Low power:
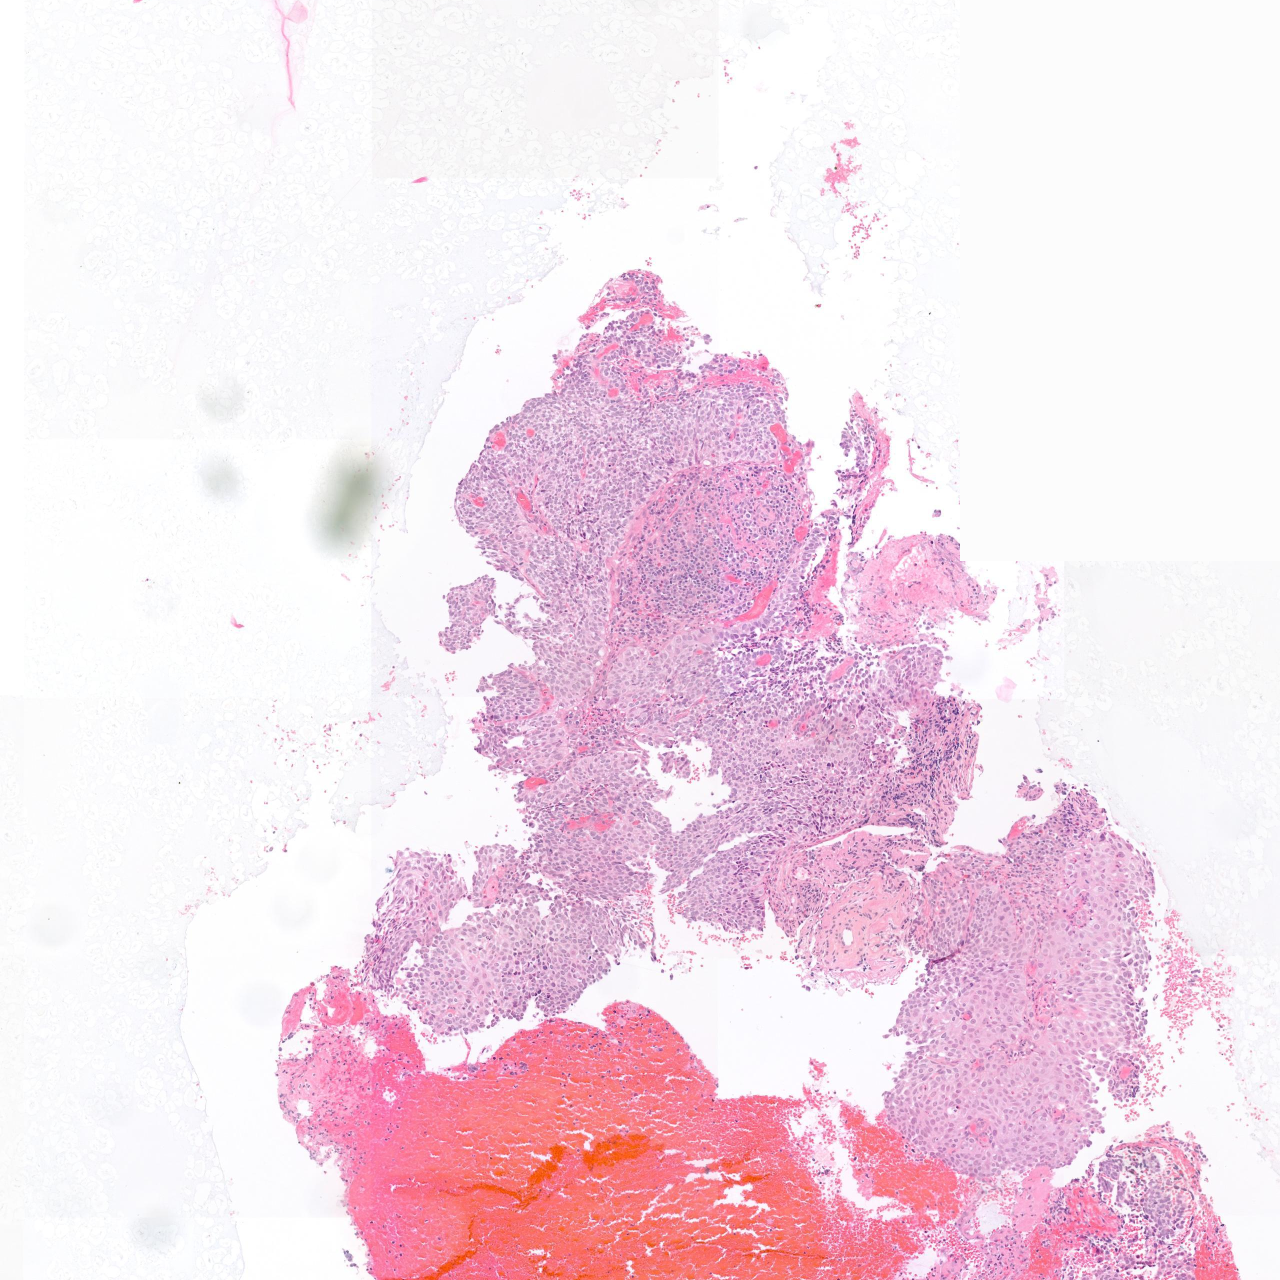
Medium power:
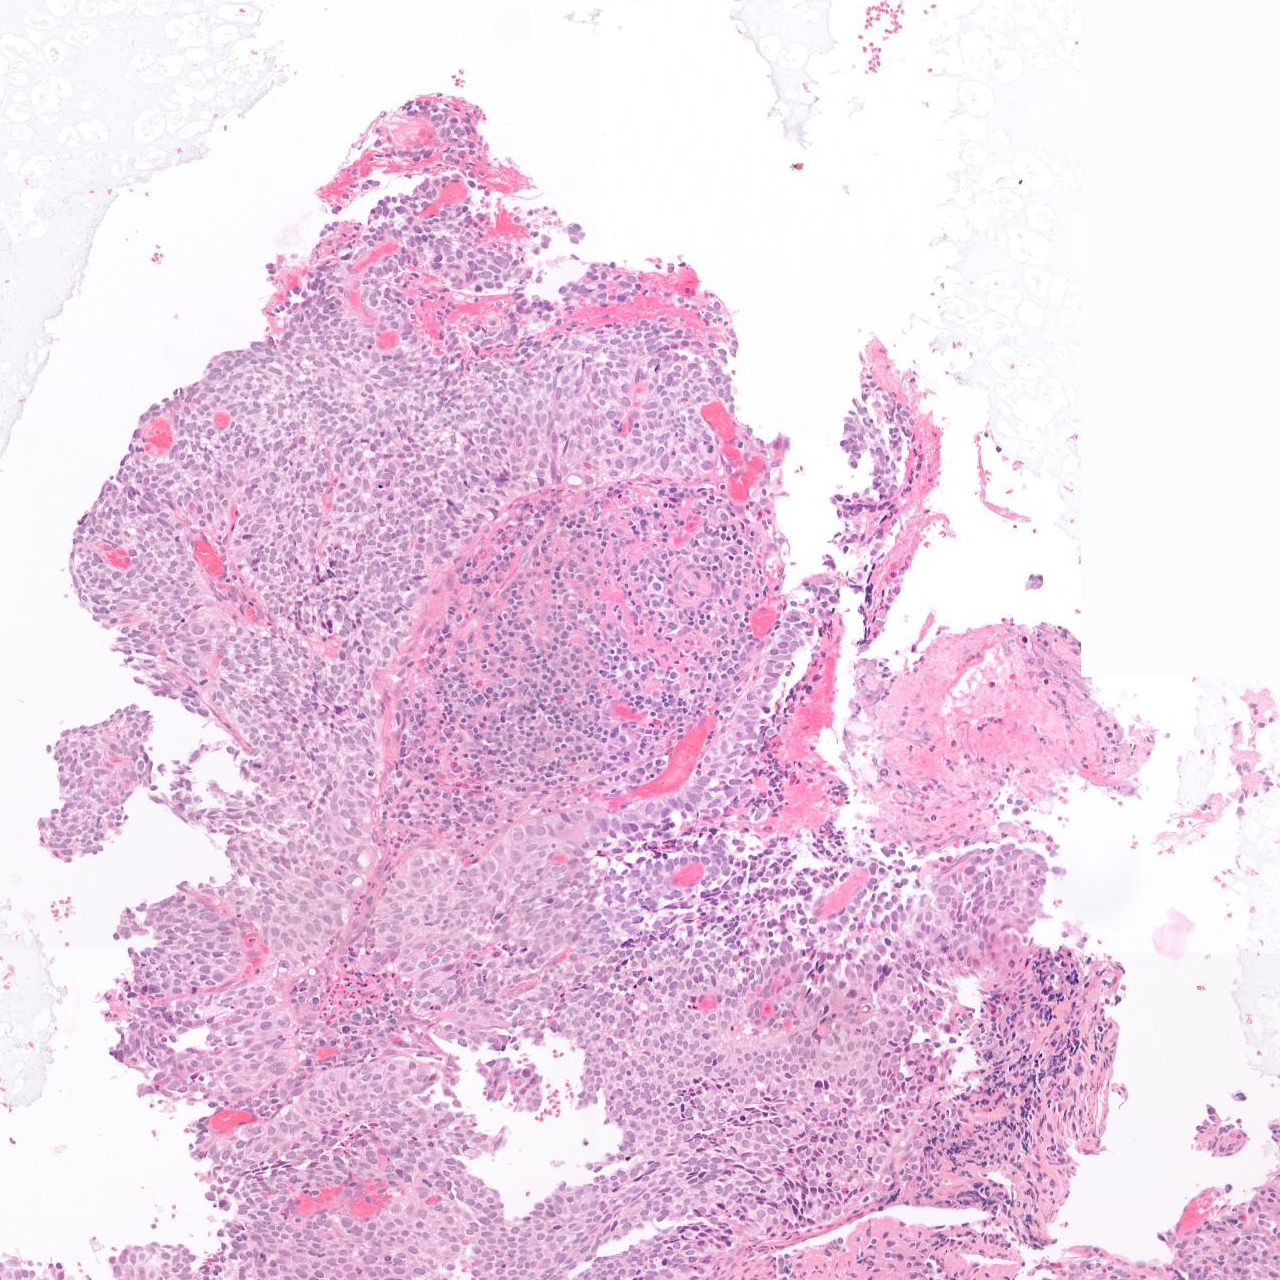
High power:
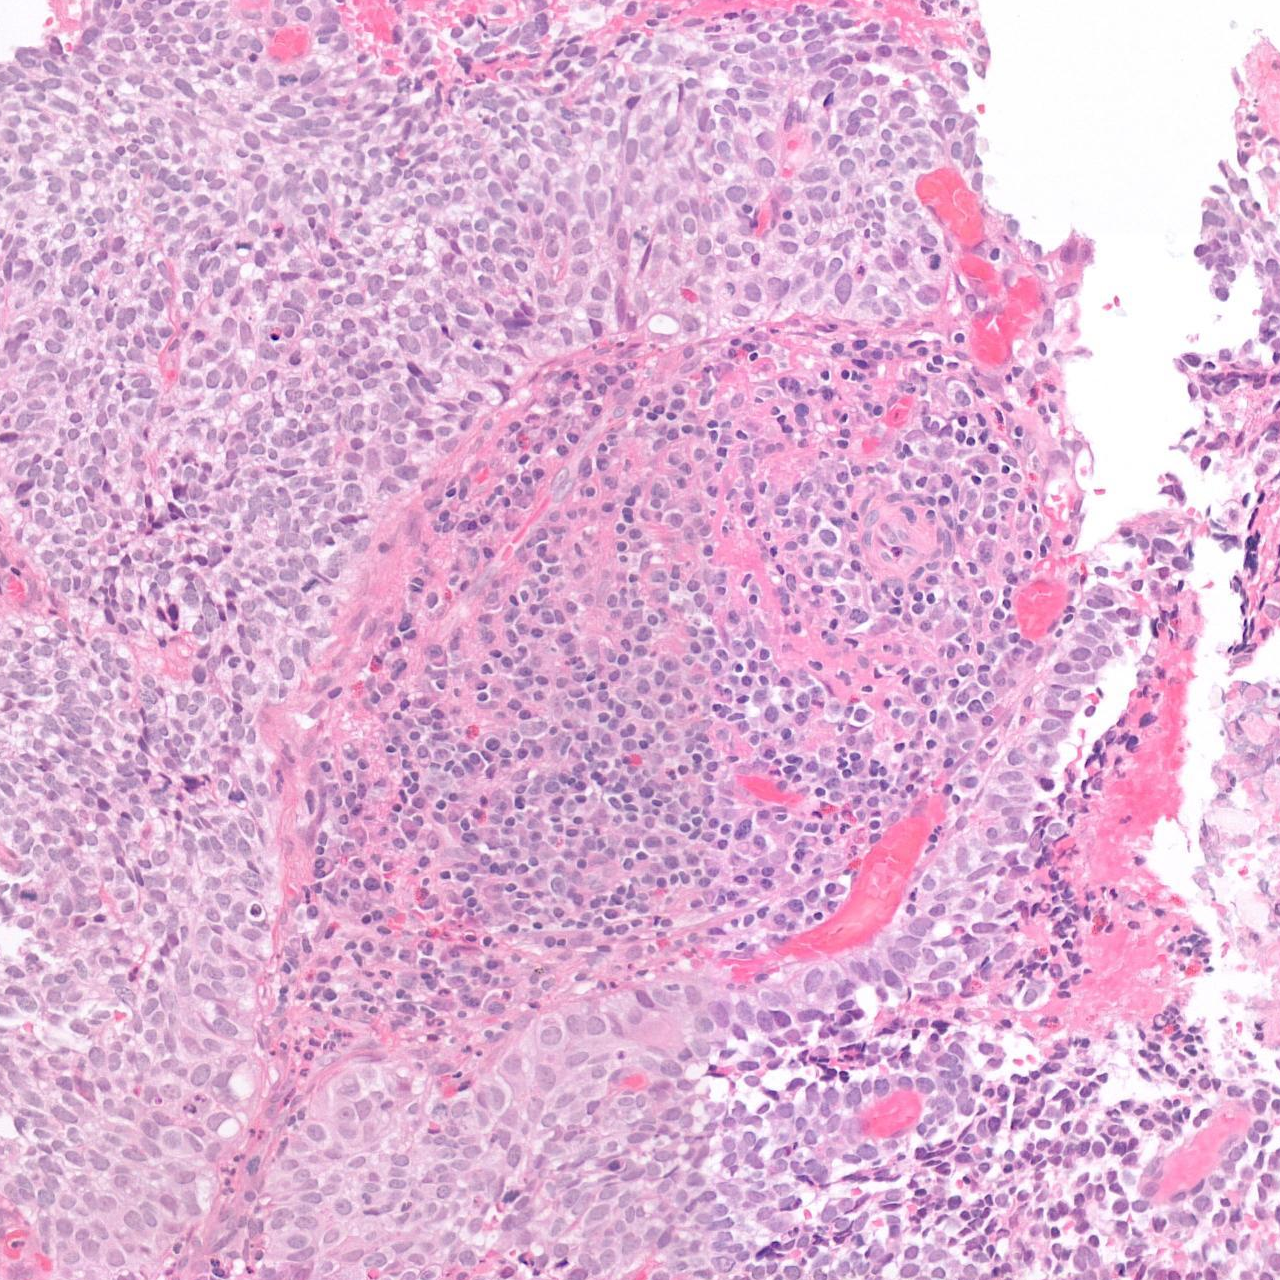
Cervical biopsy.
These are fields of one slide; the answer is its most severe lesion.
Invasive cancer (squamous carcinoma).